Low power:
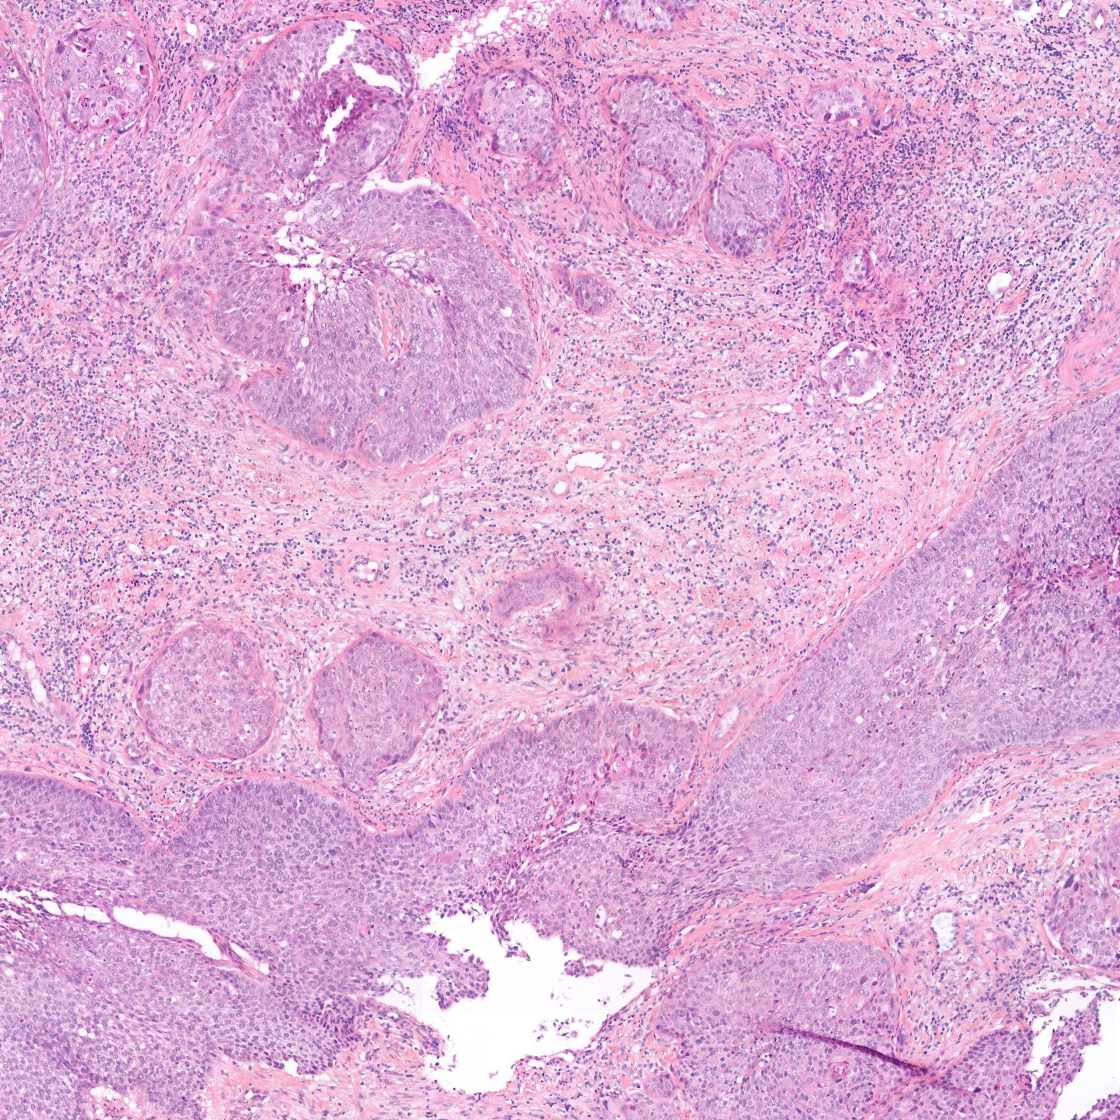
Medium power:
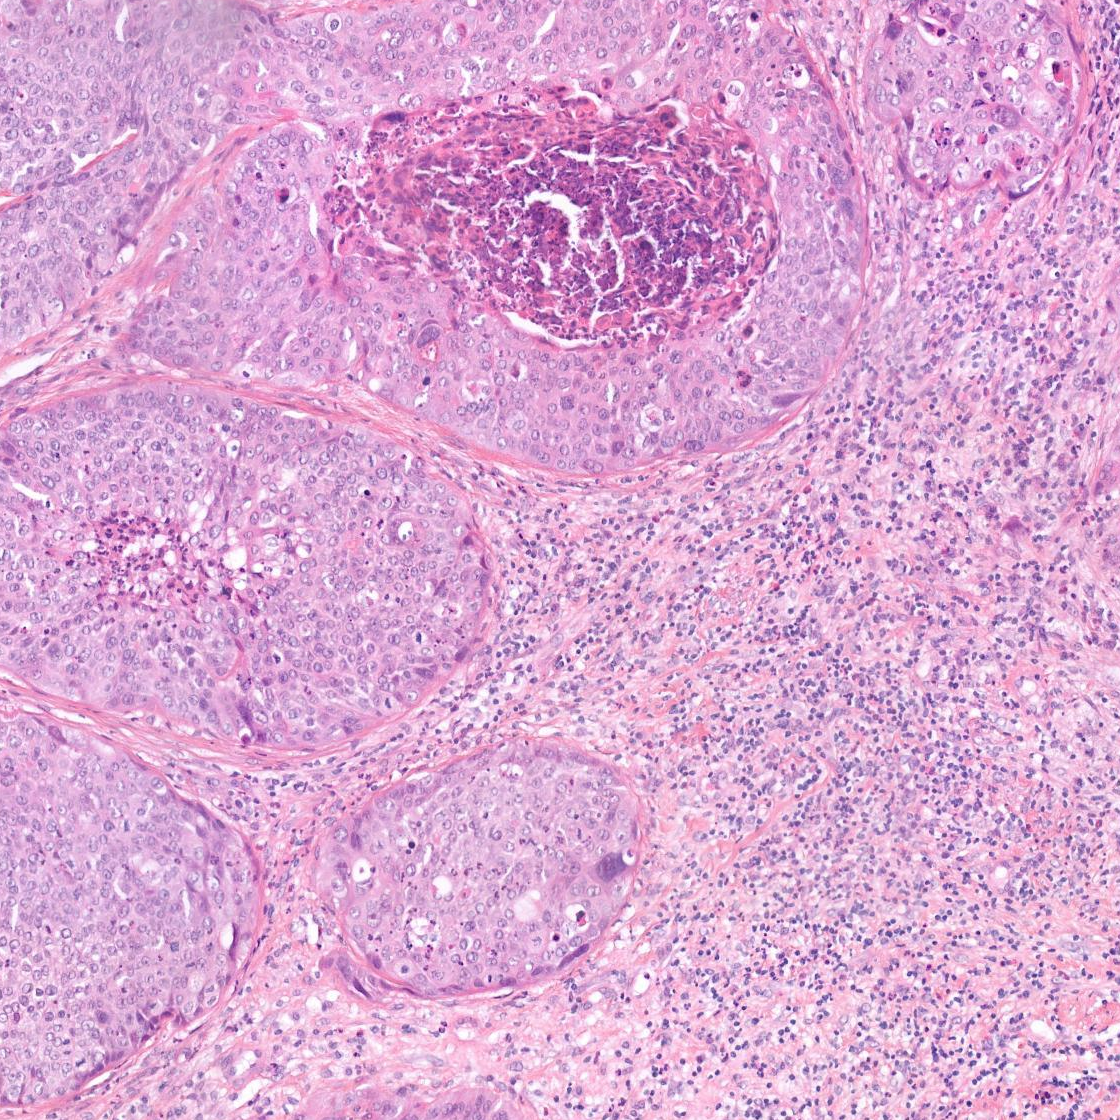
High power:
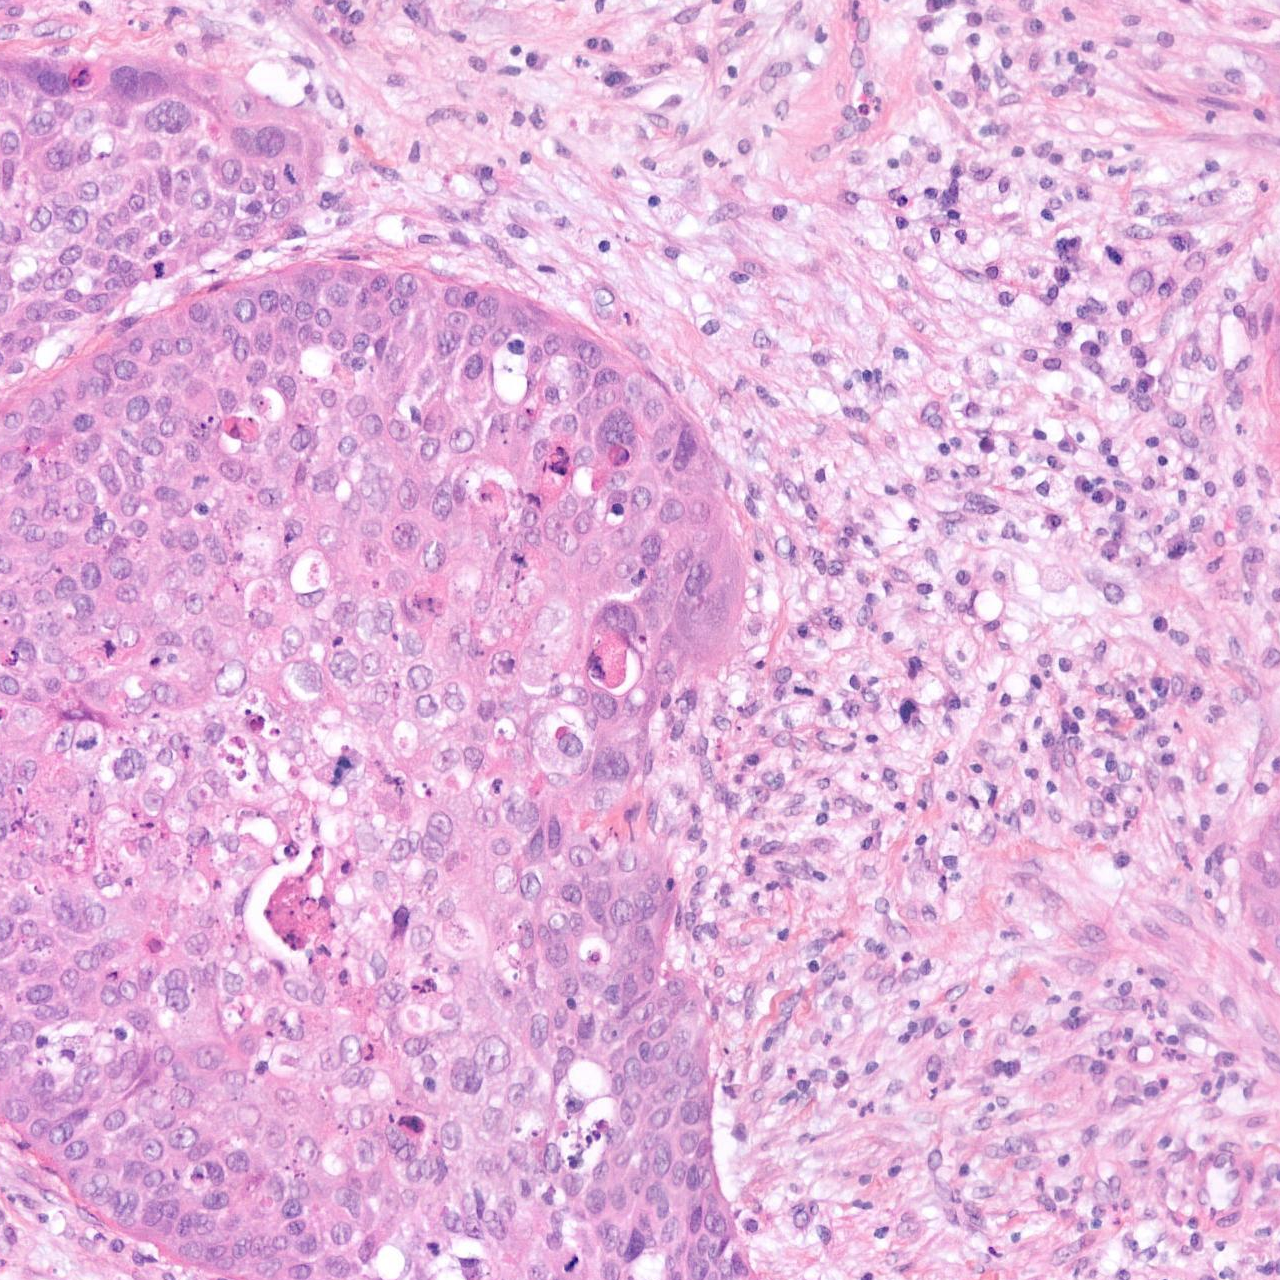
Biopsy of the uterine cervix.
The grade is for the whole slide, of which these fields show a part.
Most severe finding on the slide: invasive cancer (squamous carcinoma).